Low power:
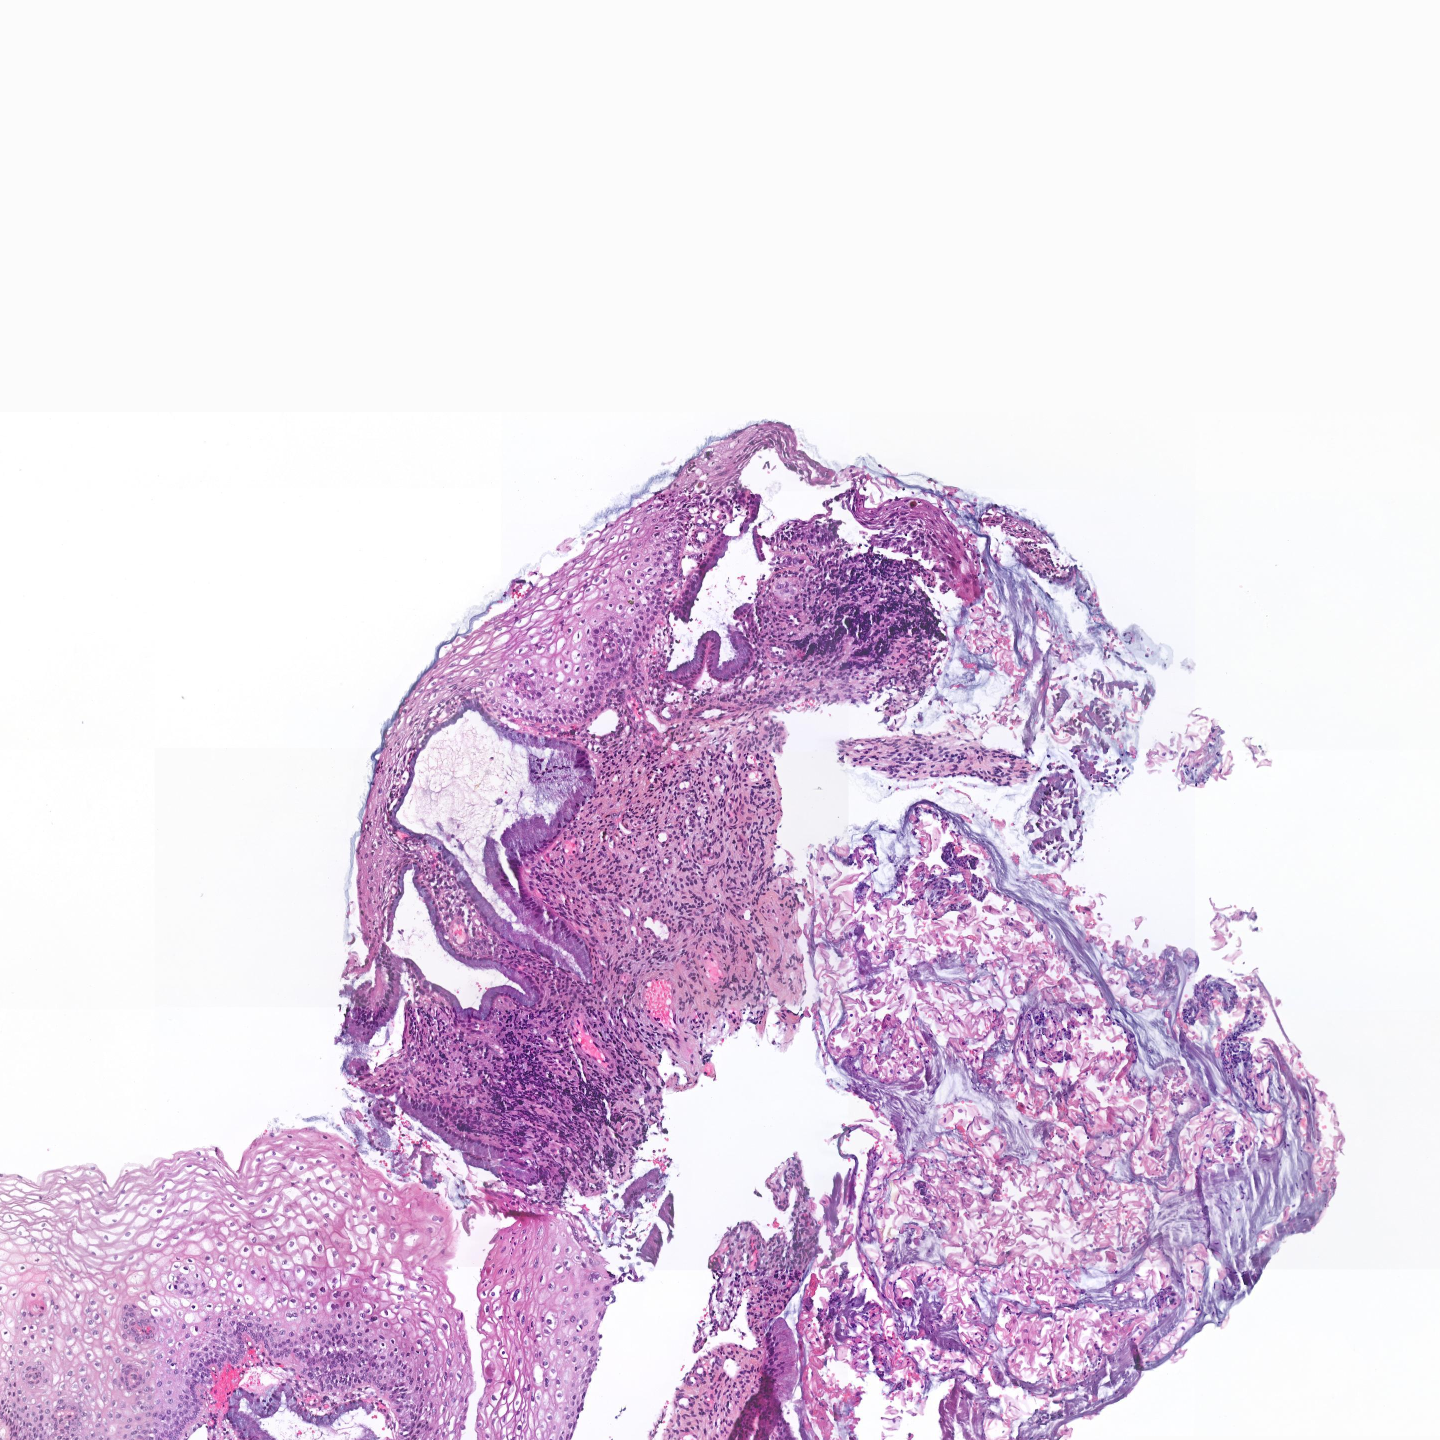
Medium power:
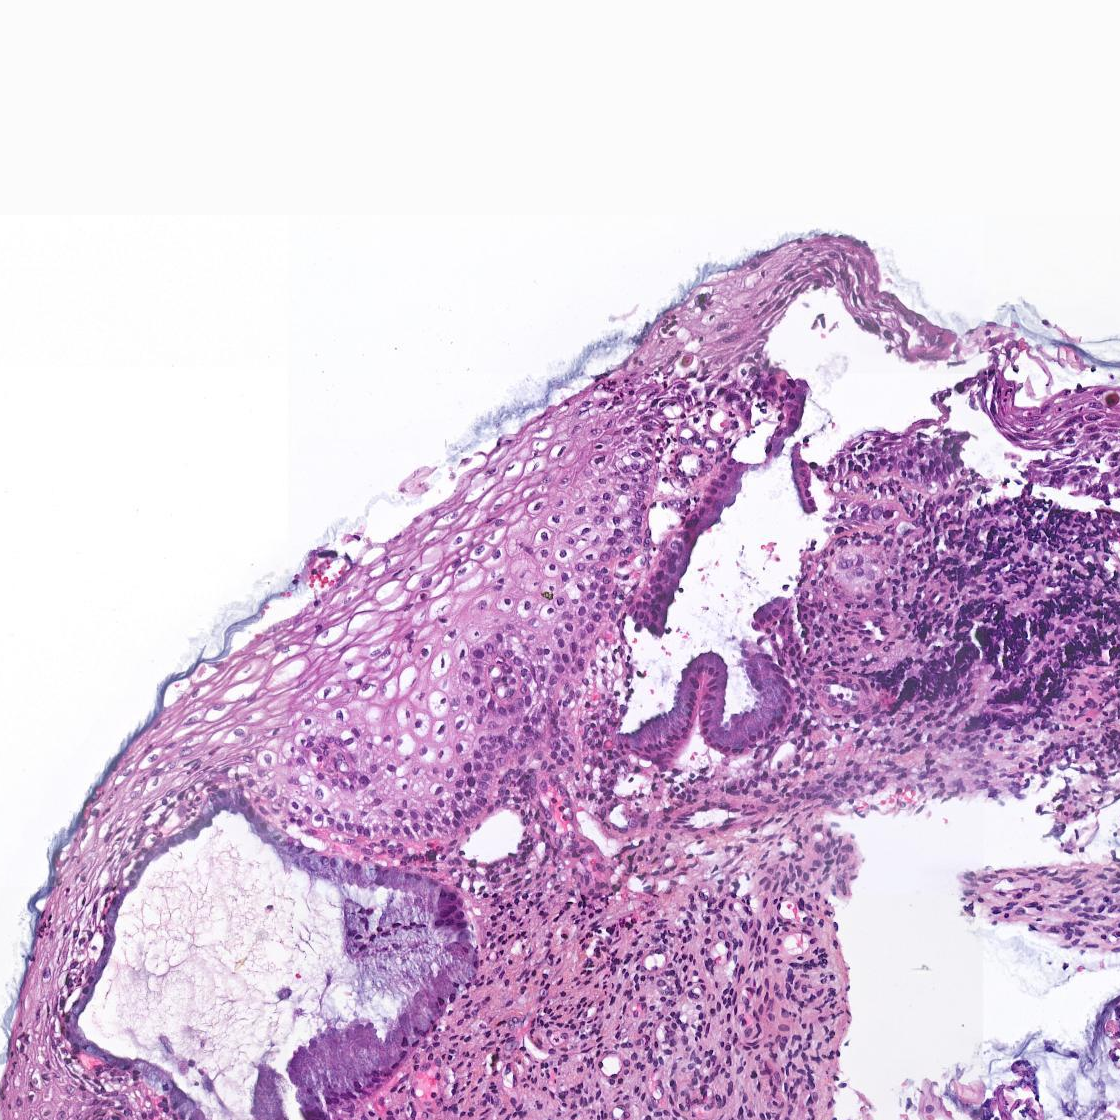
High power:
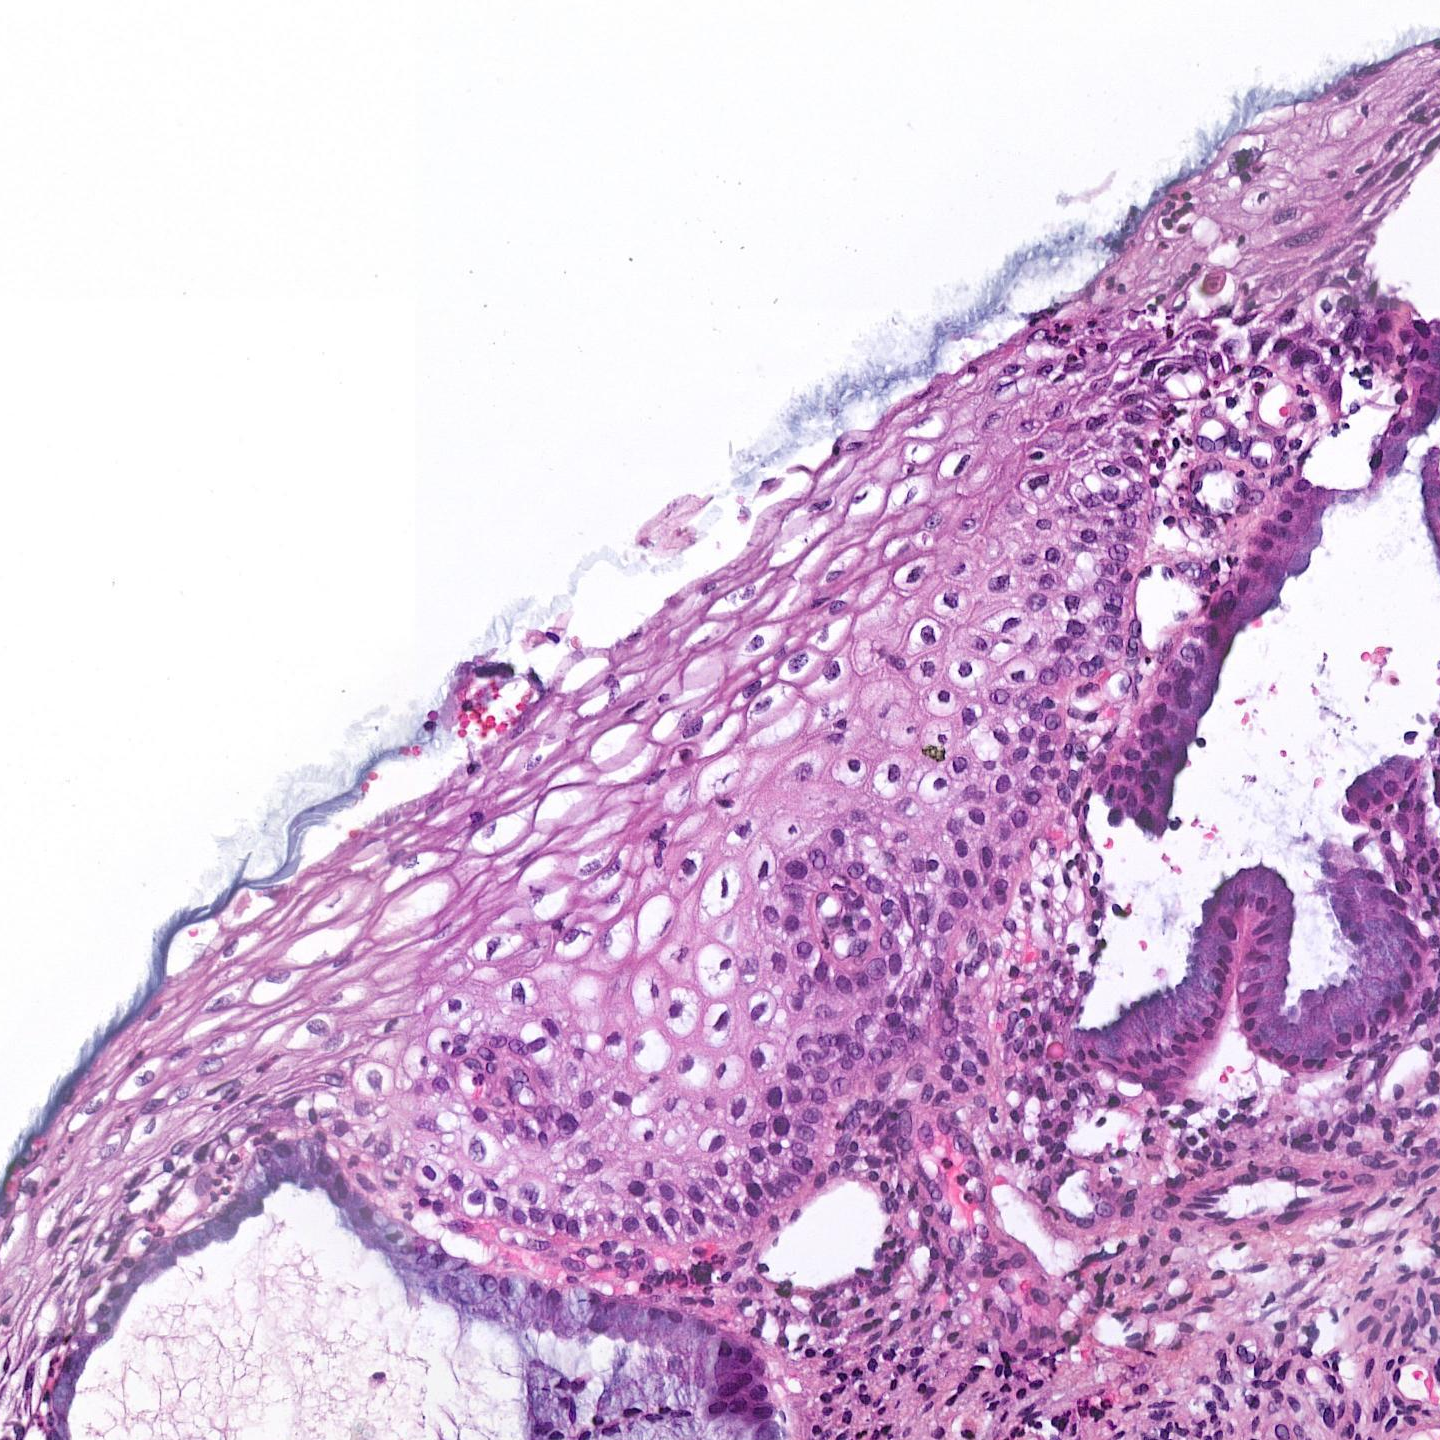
Cervical biopsy.
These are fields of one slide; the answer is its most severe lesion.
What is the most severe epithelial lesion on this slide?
Slide grade: low-grade squamous intraepithelial lesion.